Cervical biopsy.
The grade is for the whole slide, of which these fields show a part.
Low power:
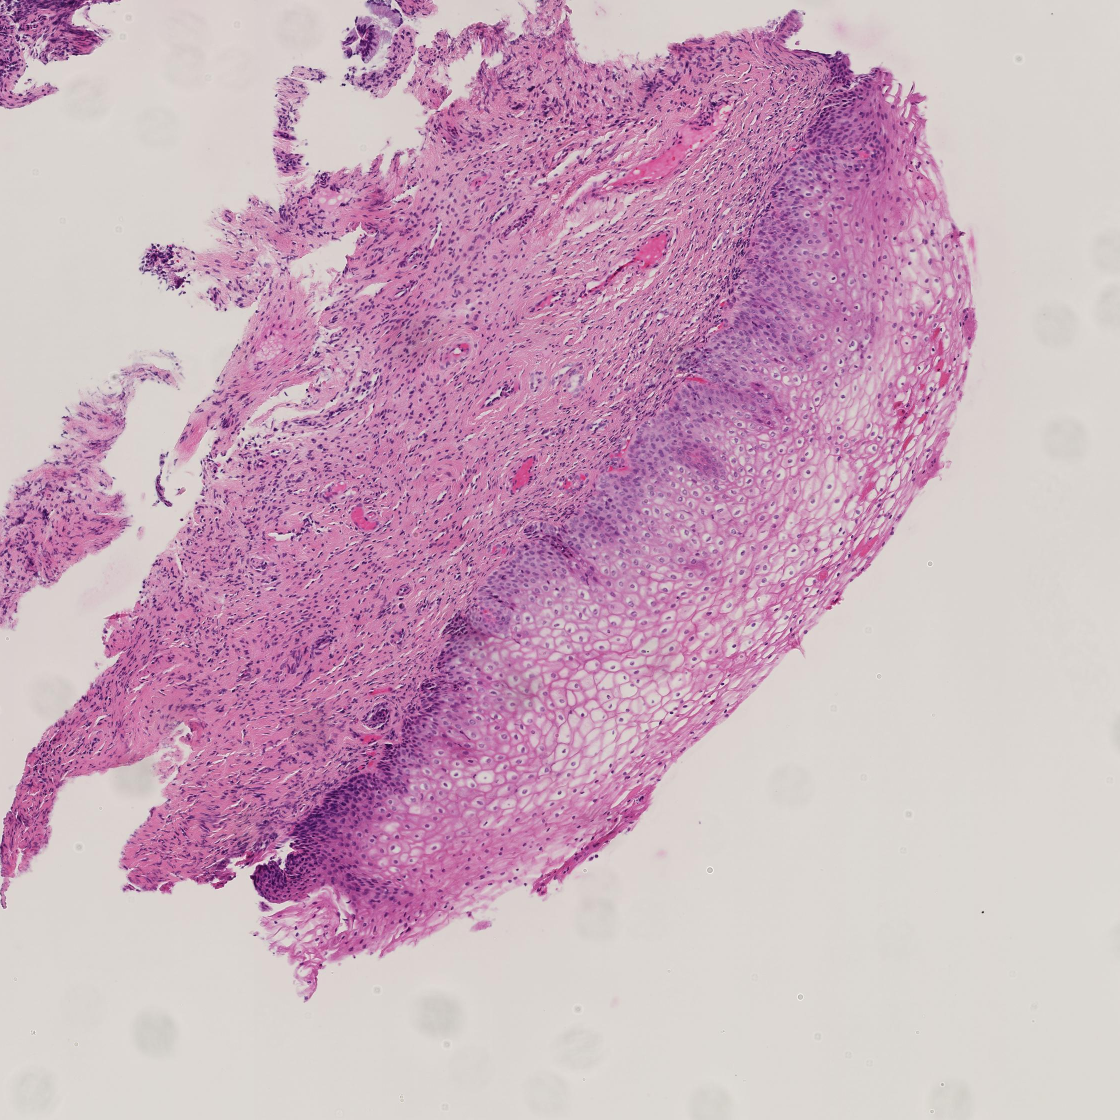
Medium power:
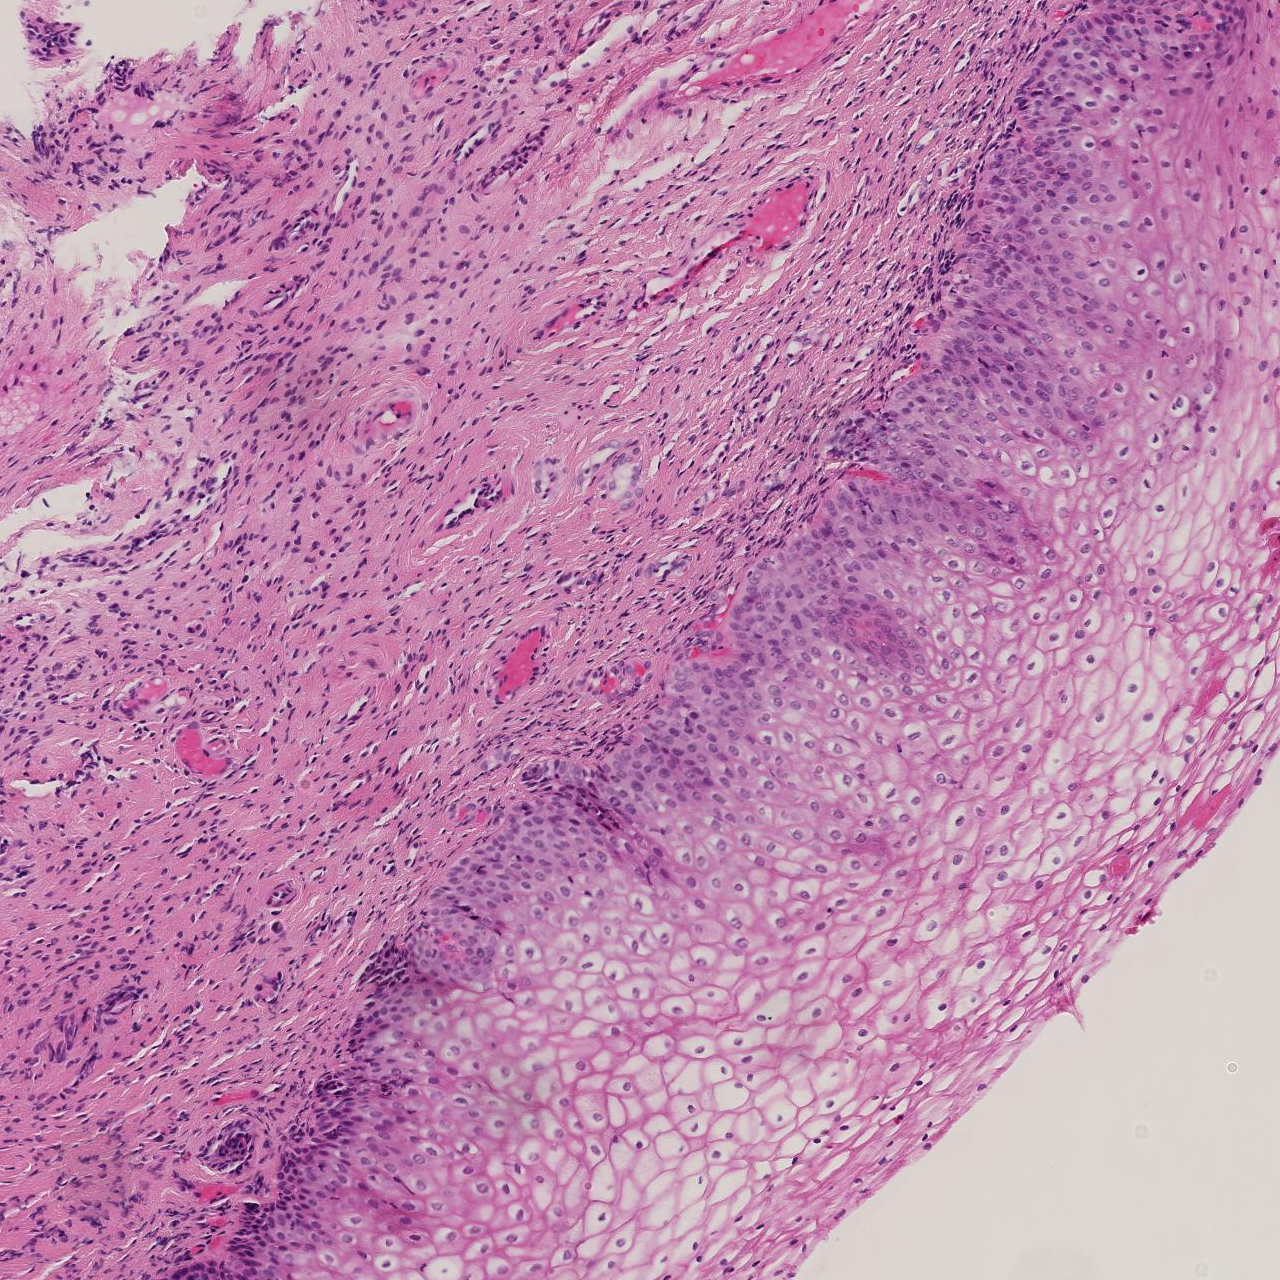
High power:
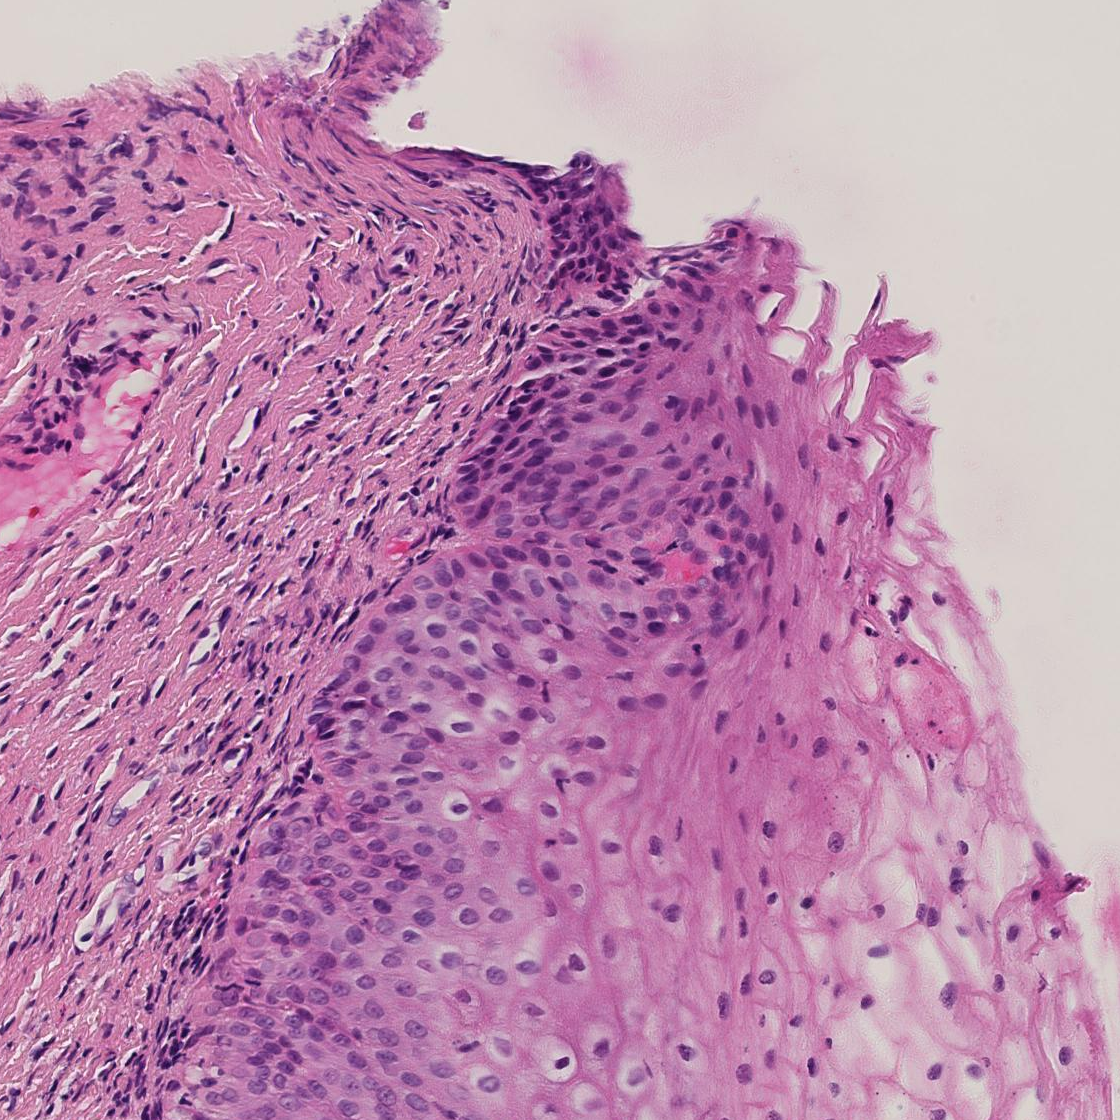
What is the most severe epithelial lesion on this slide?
Benign (normal or subnormal).